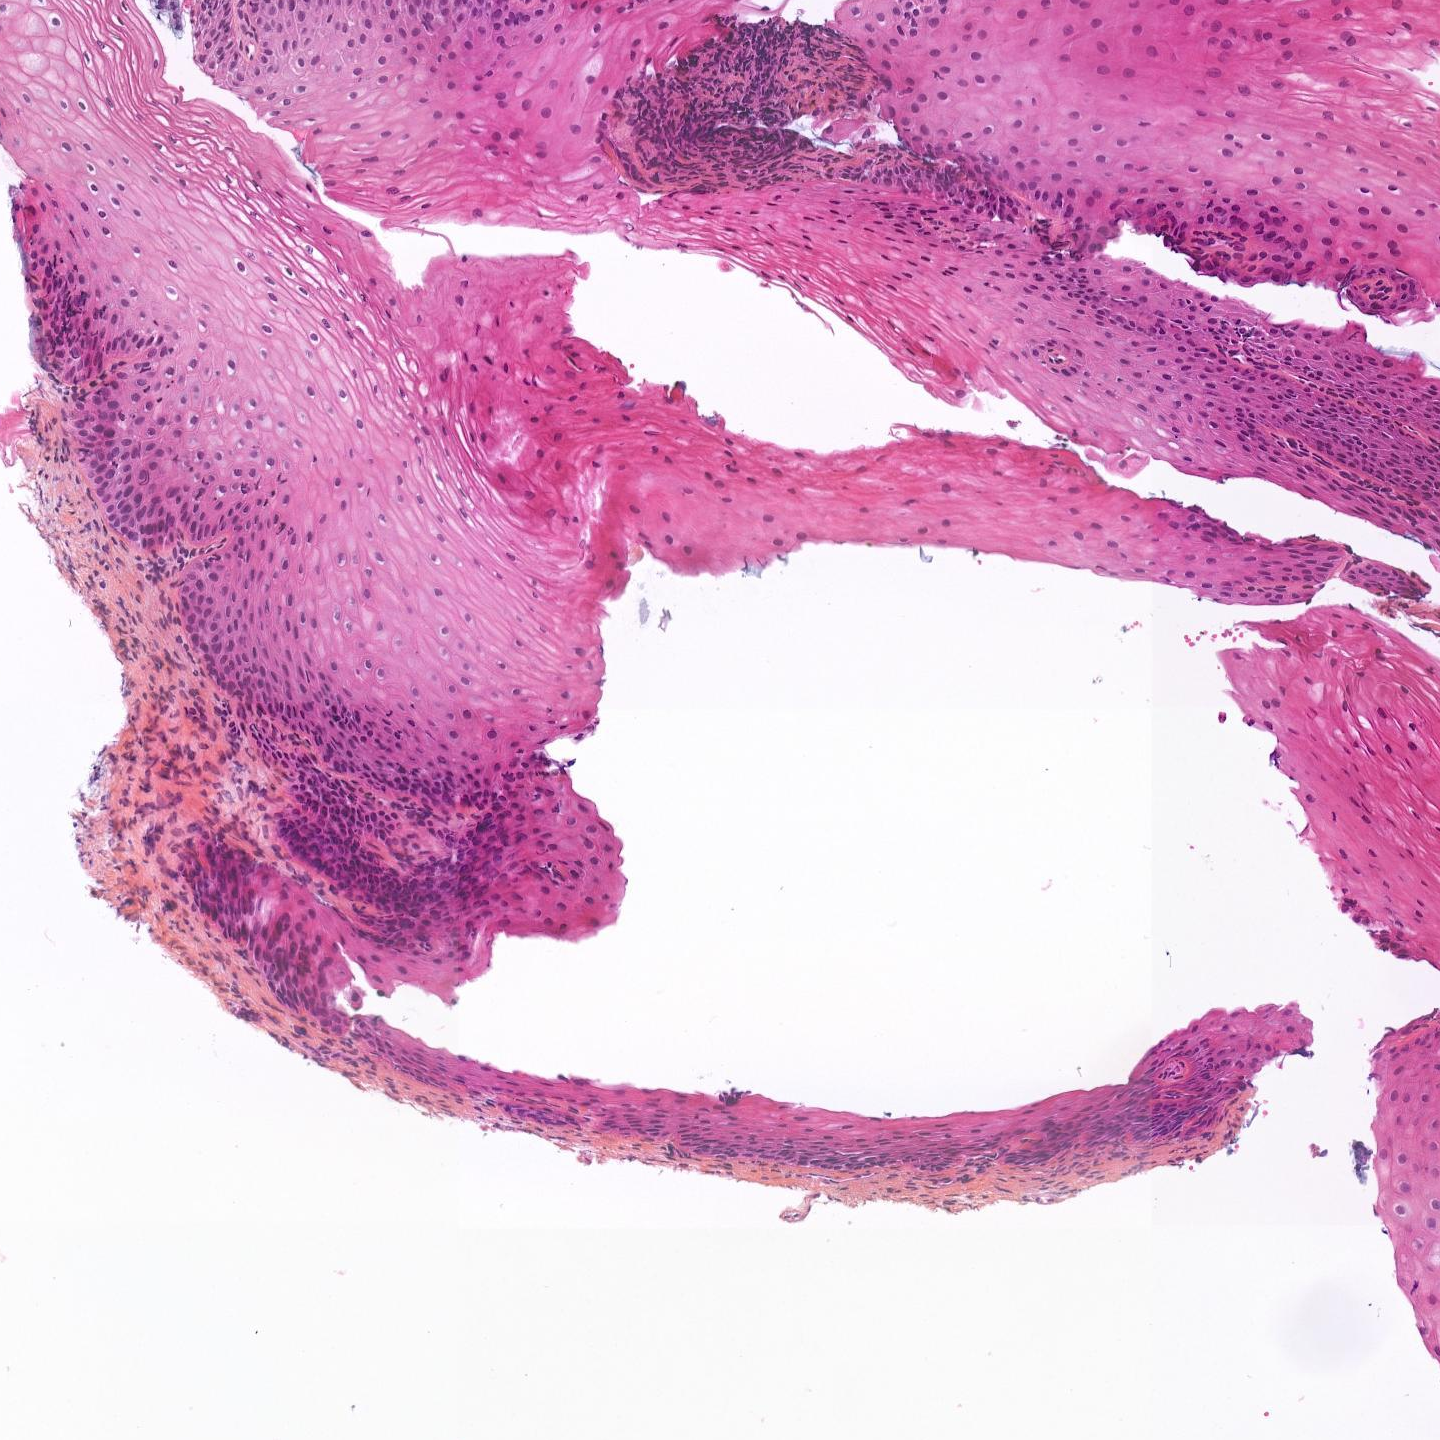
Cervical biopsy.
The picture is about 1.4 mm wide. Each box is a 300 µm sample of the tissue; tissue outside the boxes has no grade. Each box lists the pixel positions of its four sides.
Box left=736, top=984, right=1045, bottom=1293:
Benign.
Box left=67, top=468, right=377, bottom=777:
Benign.